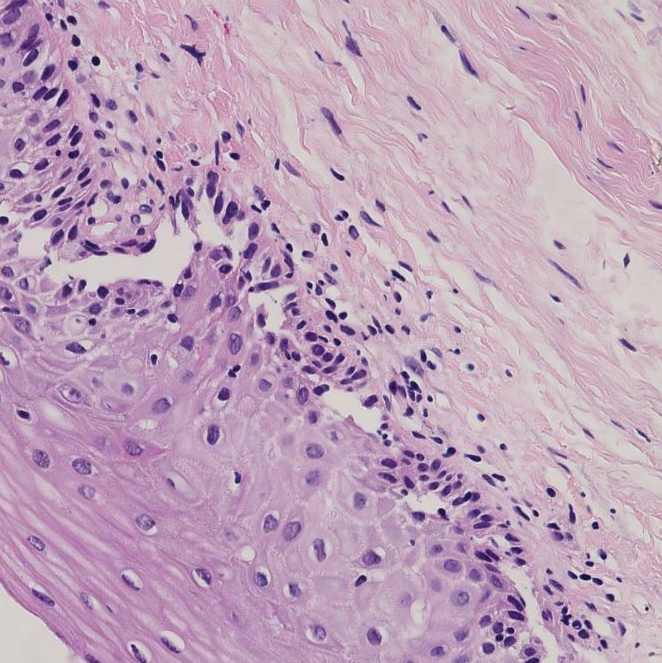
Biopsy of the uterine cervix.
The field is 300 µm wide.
Benign.